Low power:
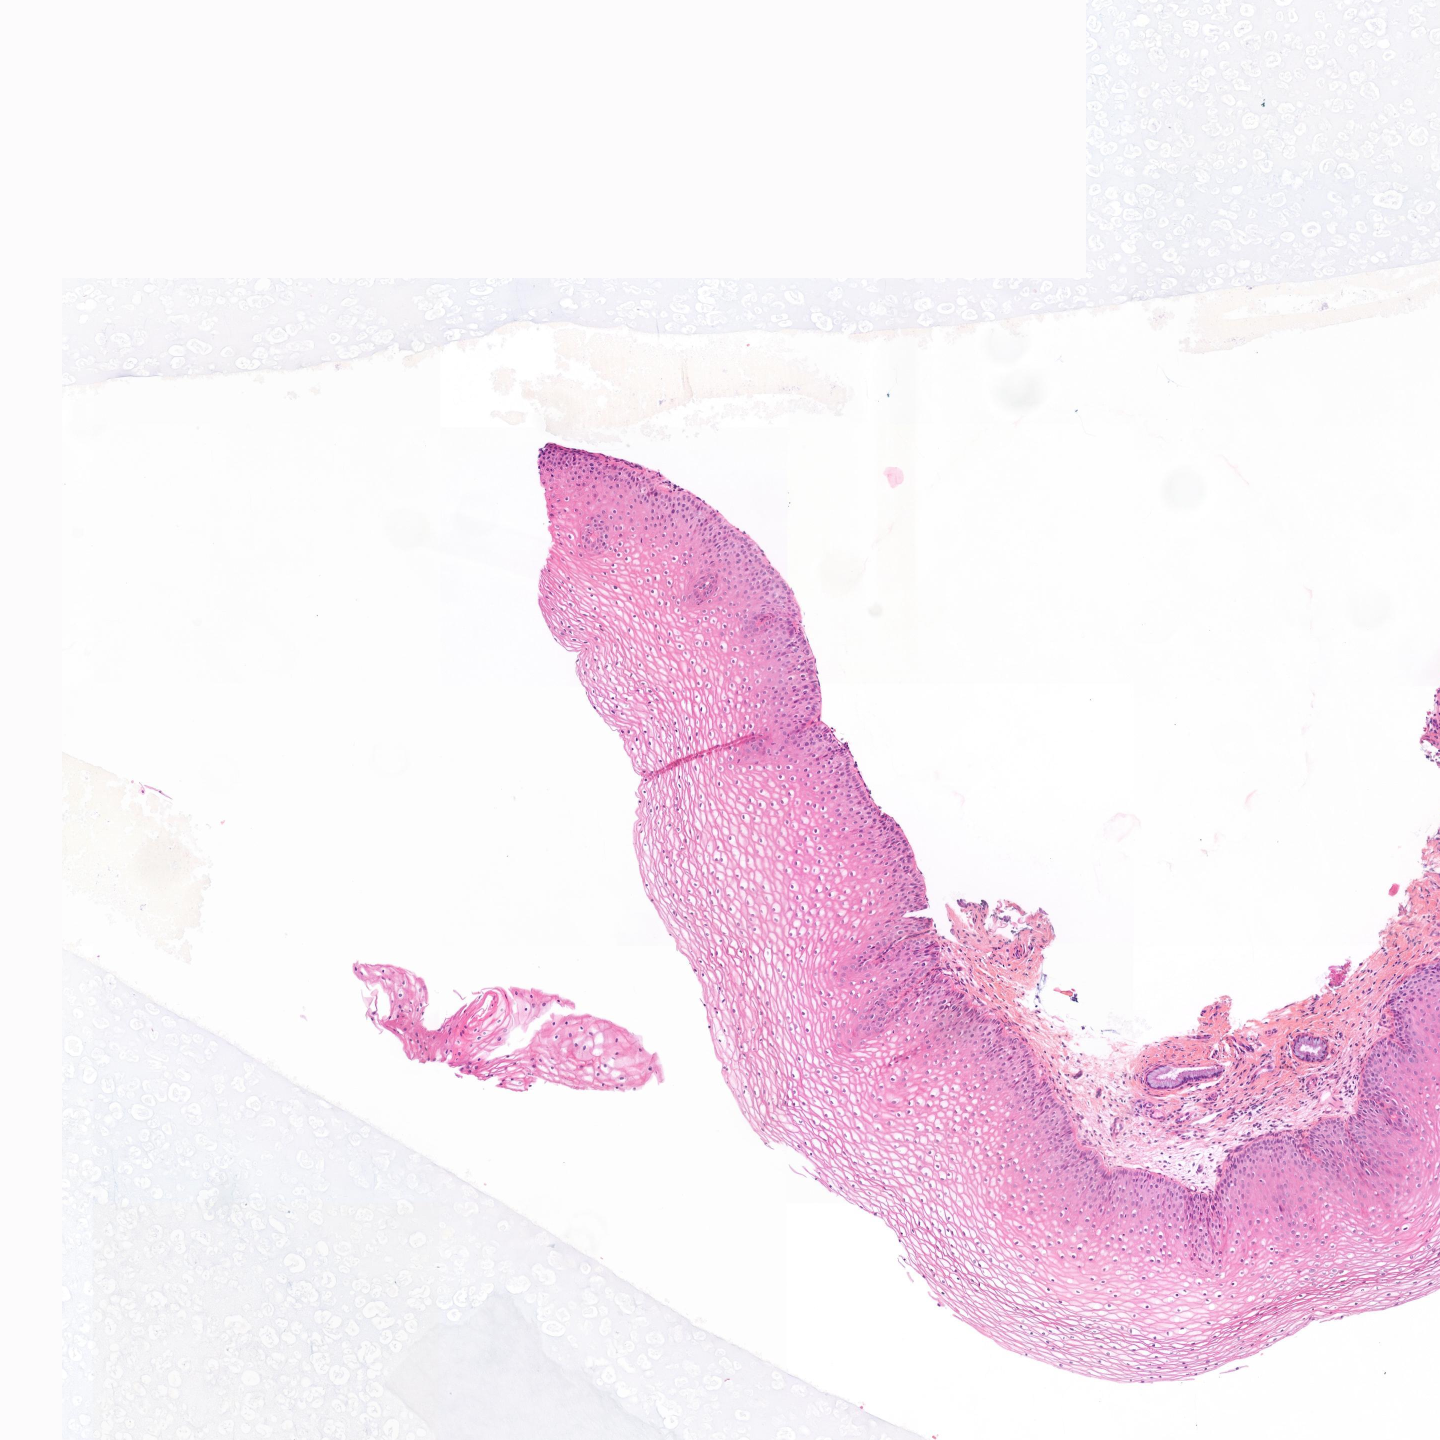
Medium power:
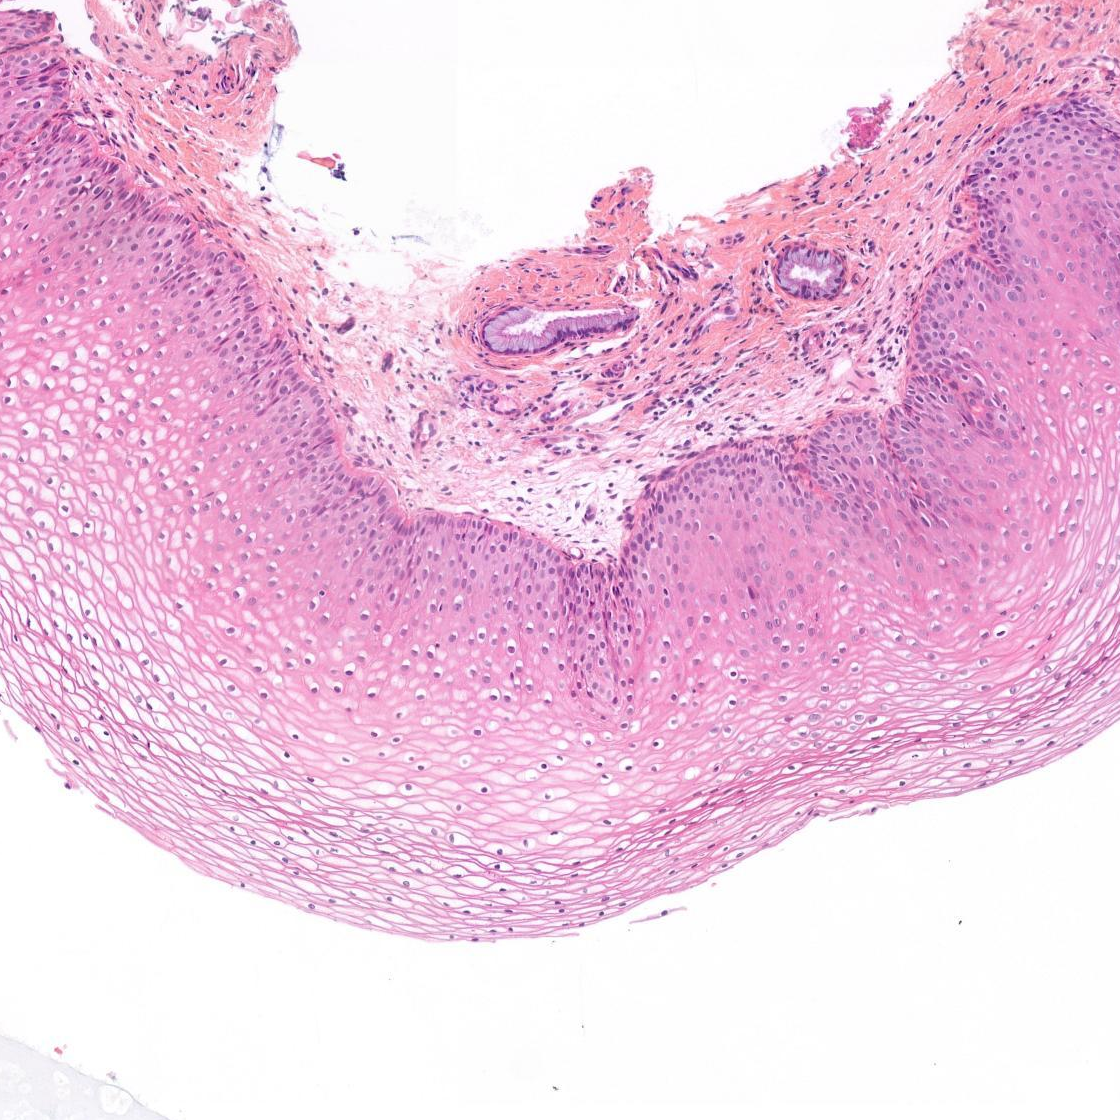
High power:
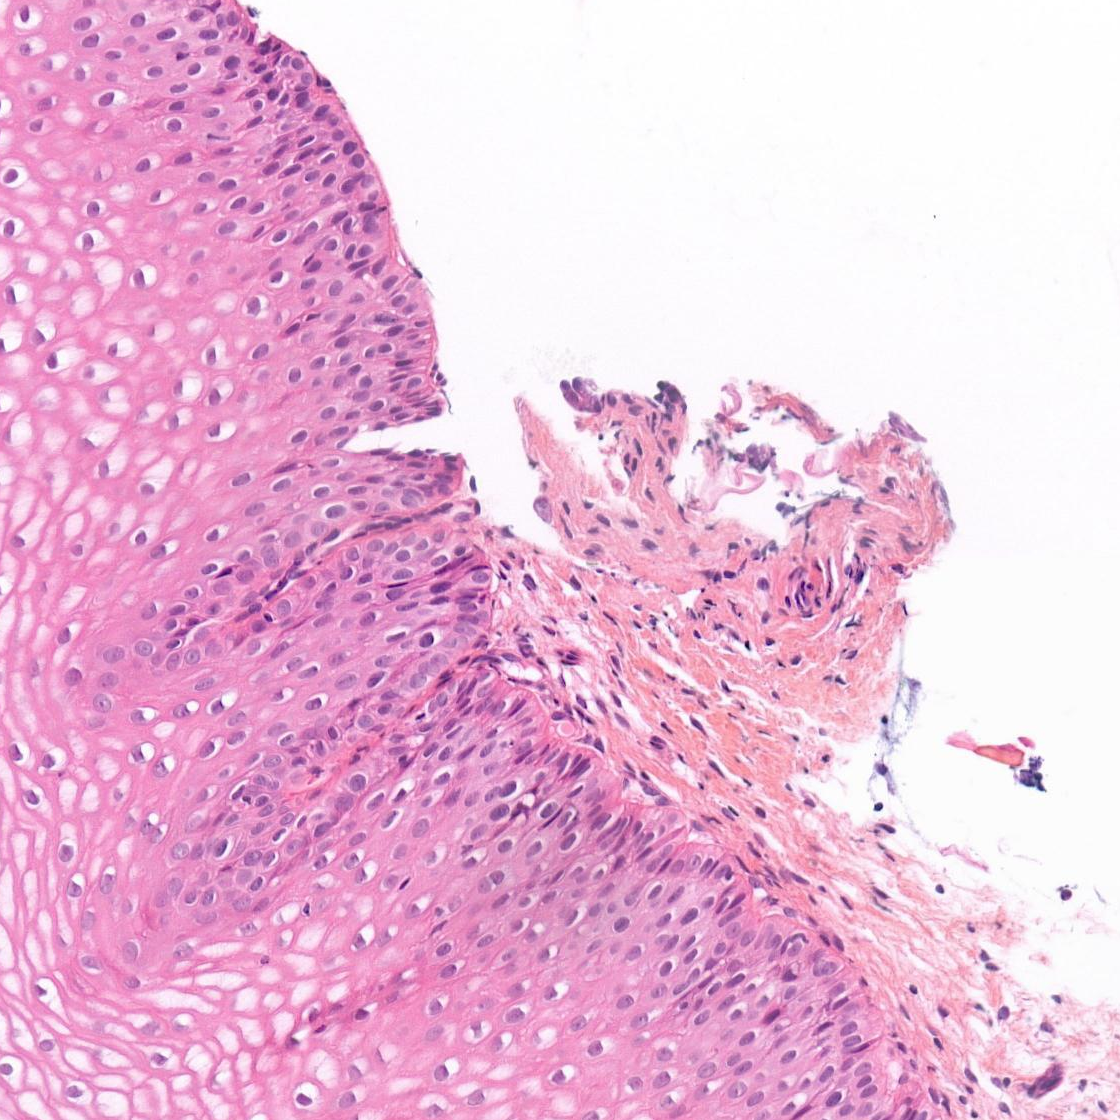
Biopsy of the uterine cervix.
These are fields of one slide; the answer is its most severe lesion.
Slide grade: benign.